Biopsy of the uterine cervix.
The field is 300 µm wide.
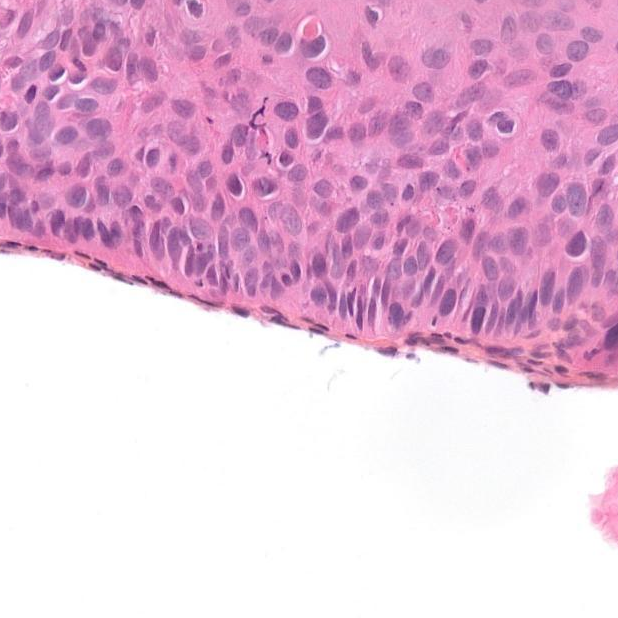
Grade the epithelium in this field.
HSIL (high-grade squamous intraepithelial lesion).